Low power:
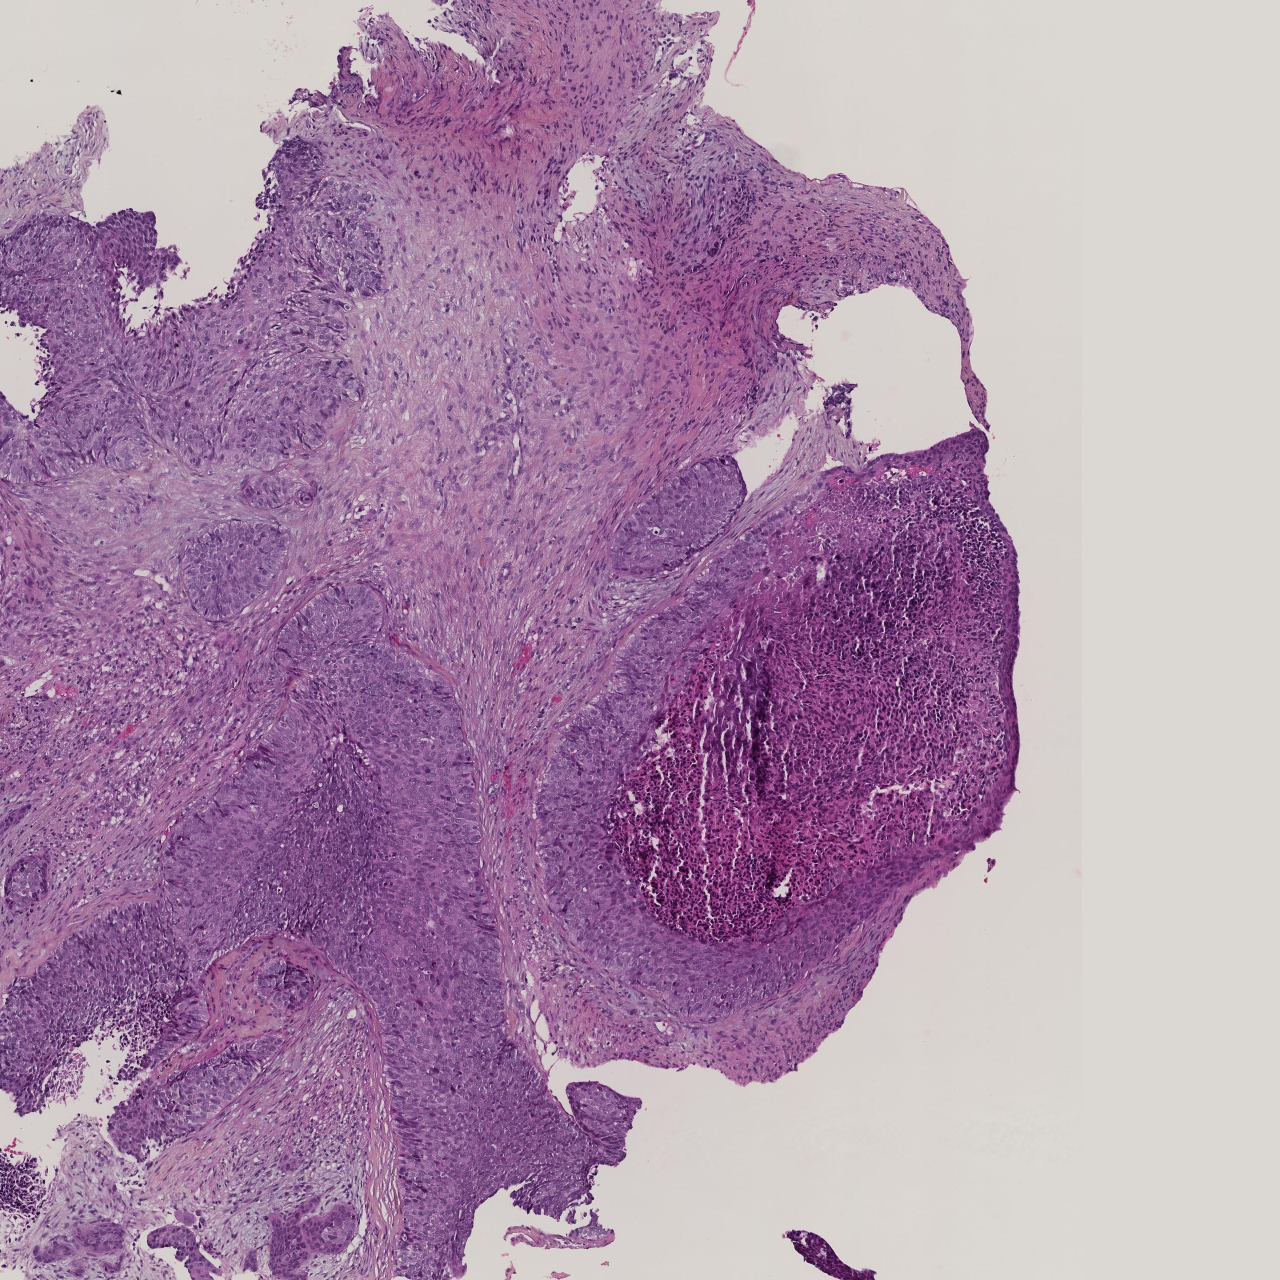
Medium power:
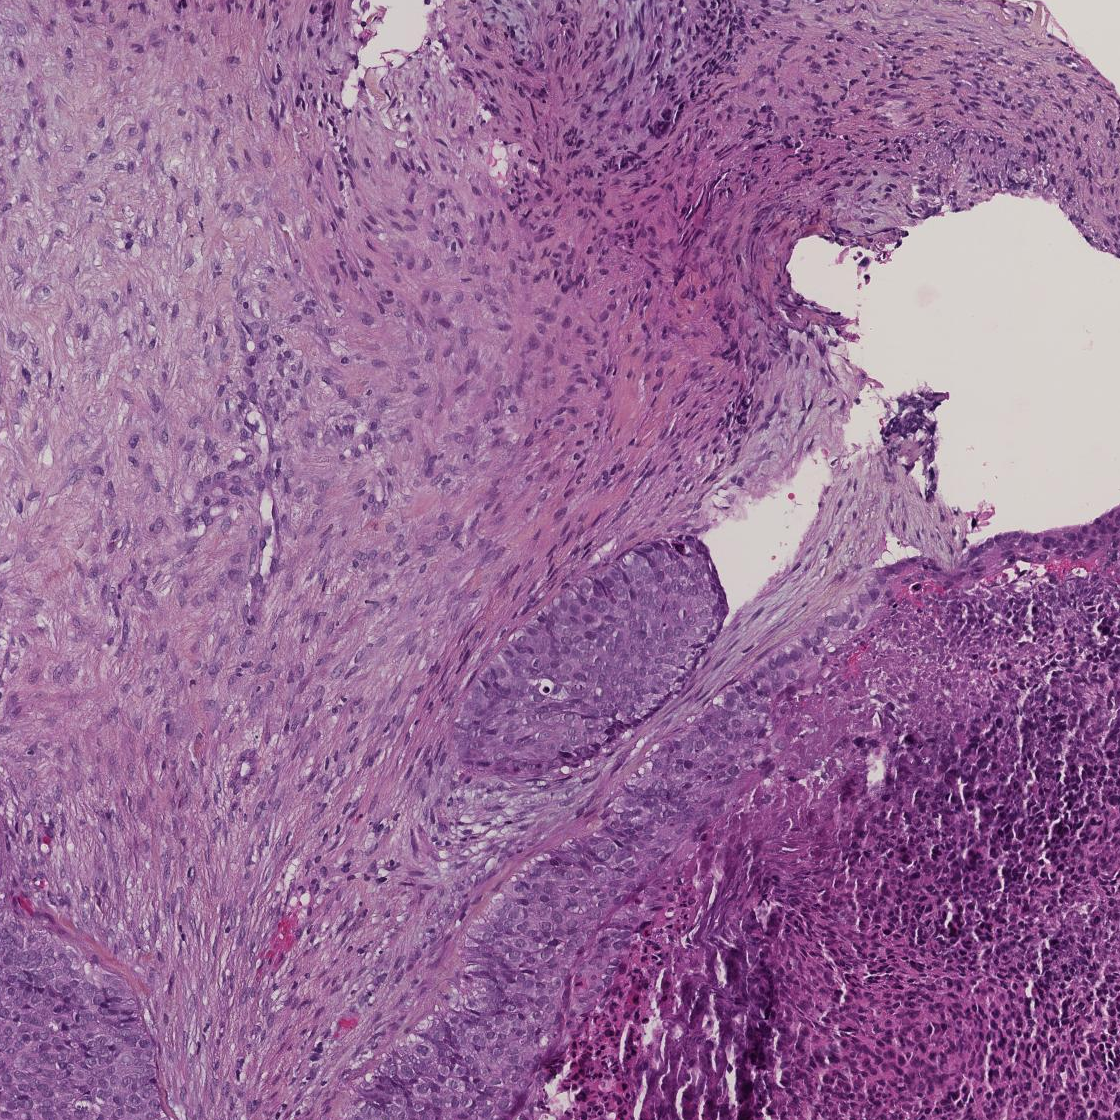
Biopsy of the uterine cervix.
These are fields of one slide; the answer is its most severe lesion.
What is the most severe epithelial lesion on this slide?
Invasive cancer (squamous carcinoma).